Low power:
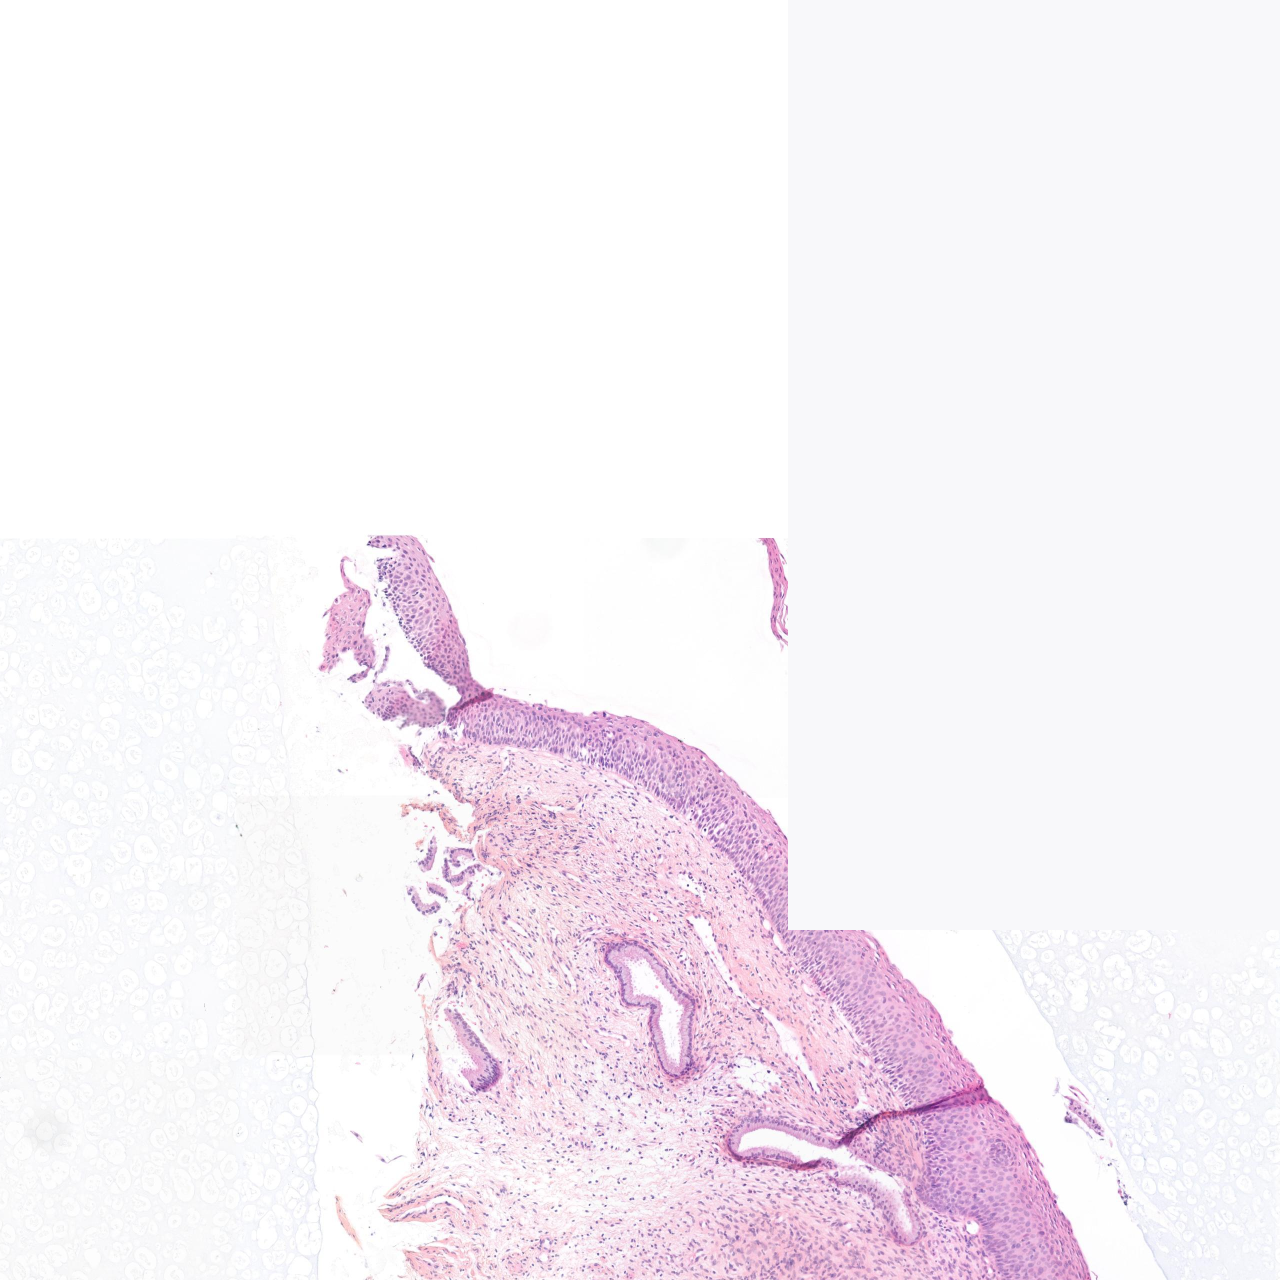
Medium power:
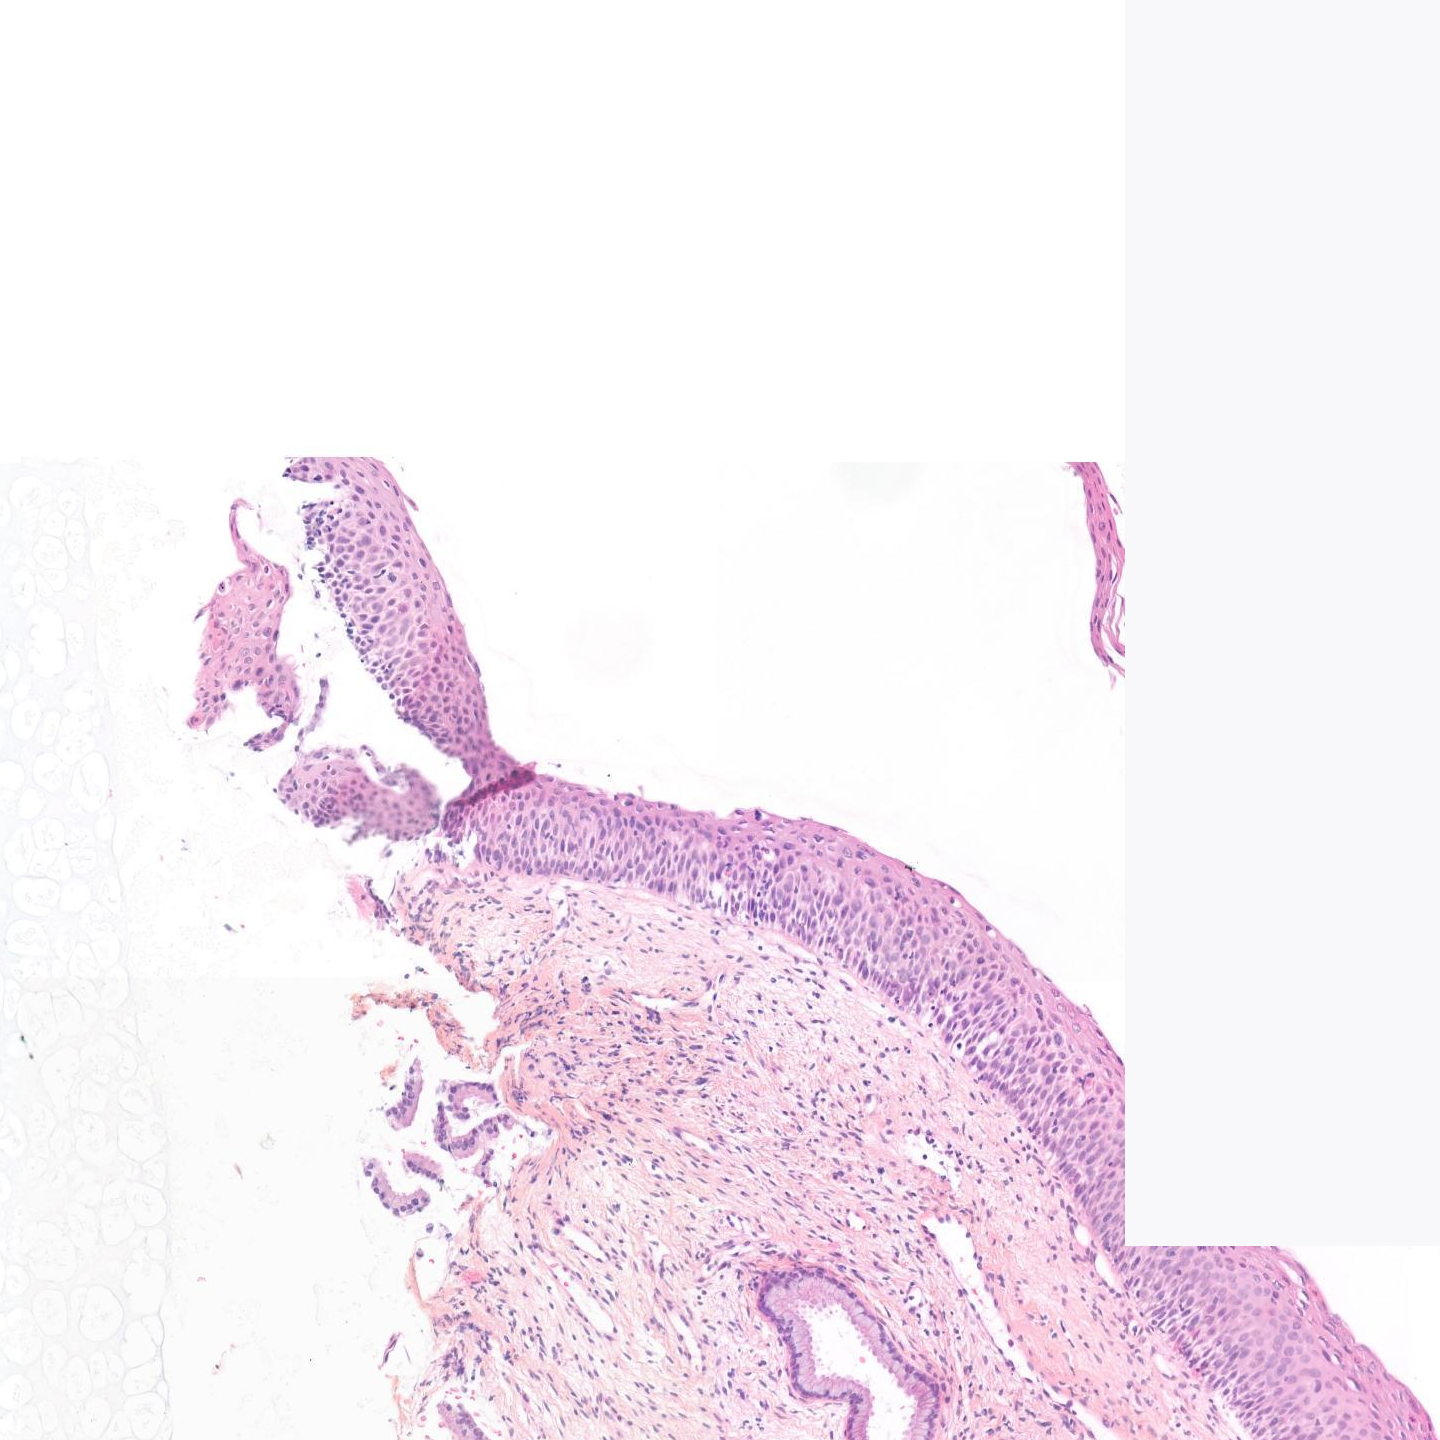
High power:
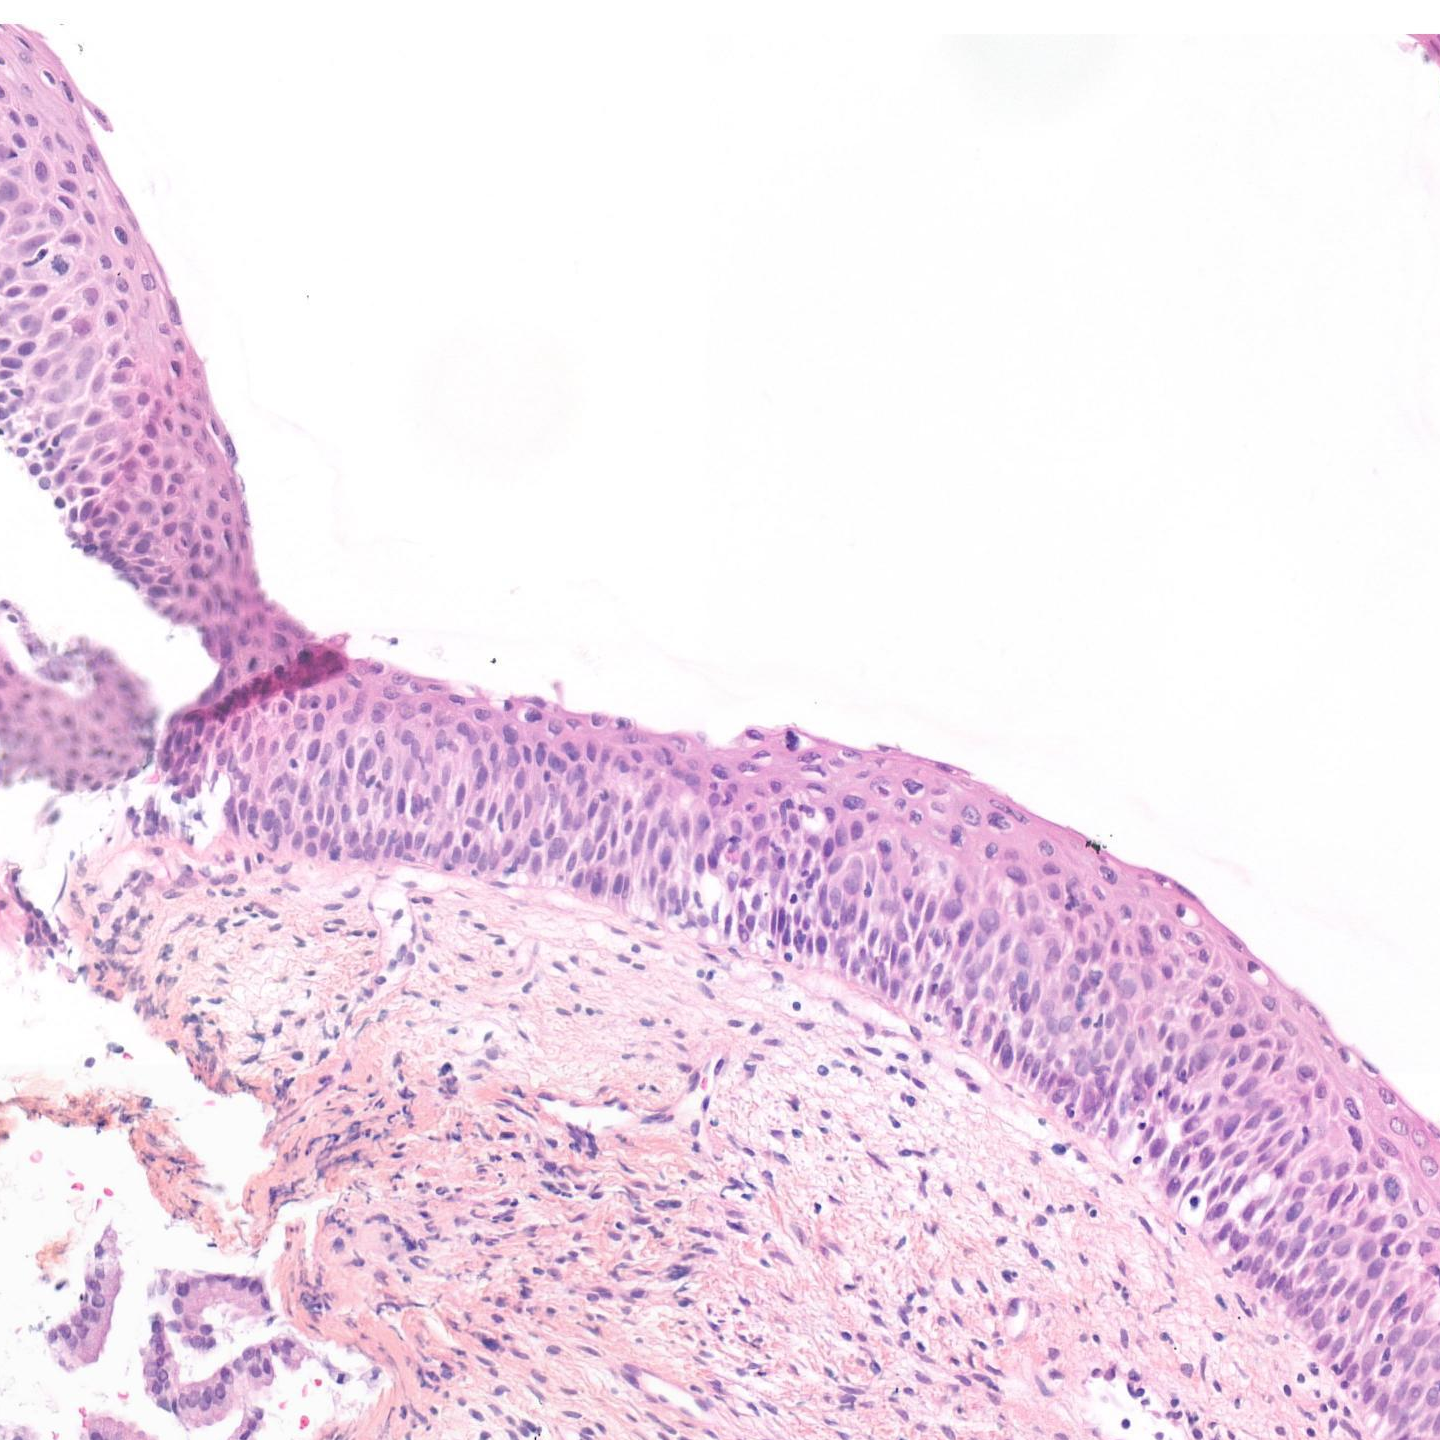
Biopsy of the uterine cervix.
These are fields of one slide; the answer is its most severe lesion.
Most severe finding on the slide: high-grade squamous intraepithelial lesion.